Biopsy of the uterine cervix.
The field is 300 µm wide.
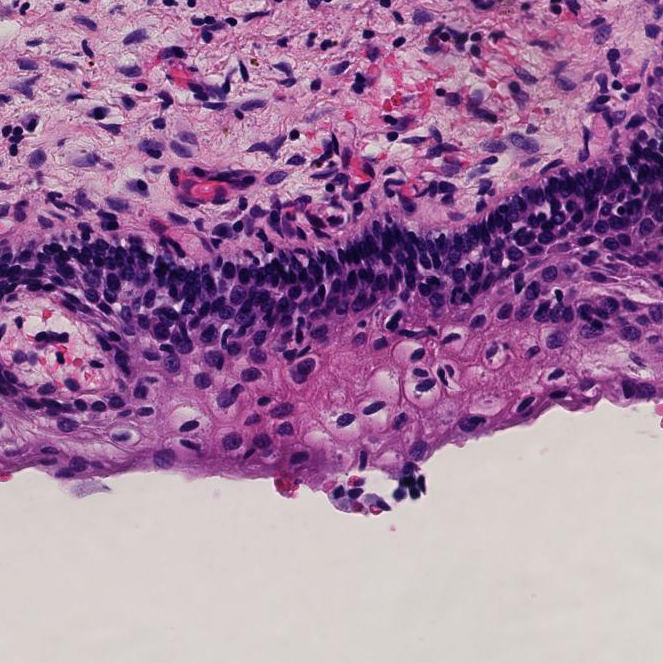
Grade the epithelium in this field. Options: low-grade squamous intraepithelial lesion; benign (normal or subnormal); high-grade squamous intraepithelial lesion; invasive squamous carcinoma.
Low-grade squamous intraepithelial lesion.